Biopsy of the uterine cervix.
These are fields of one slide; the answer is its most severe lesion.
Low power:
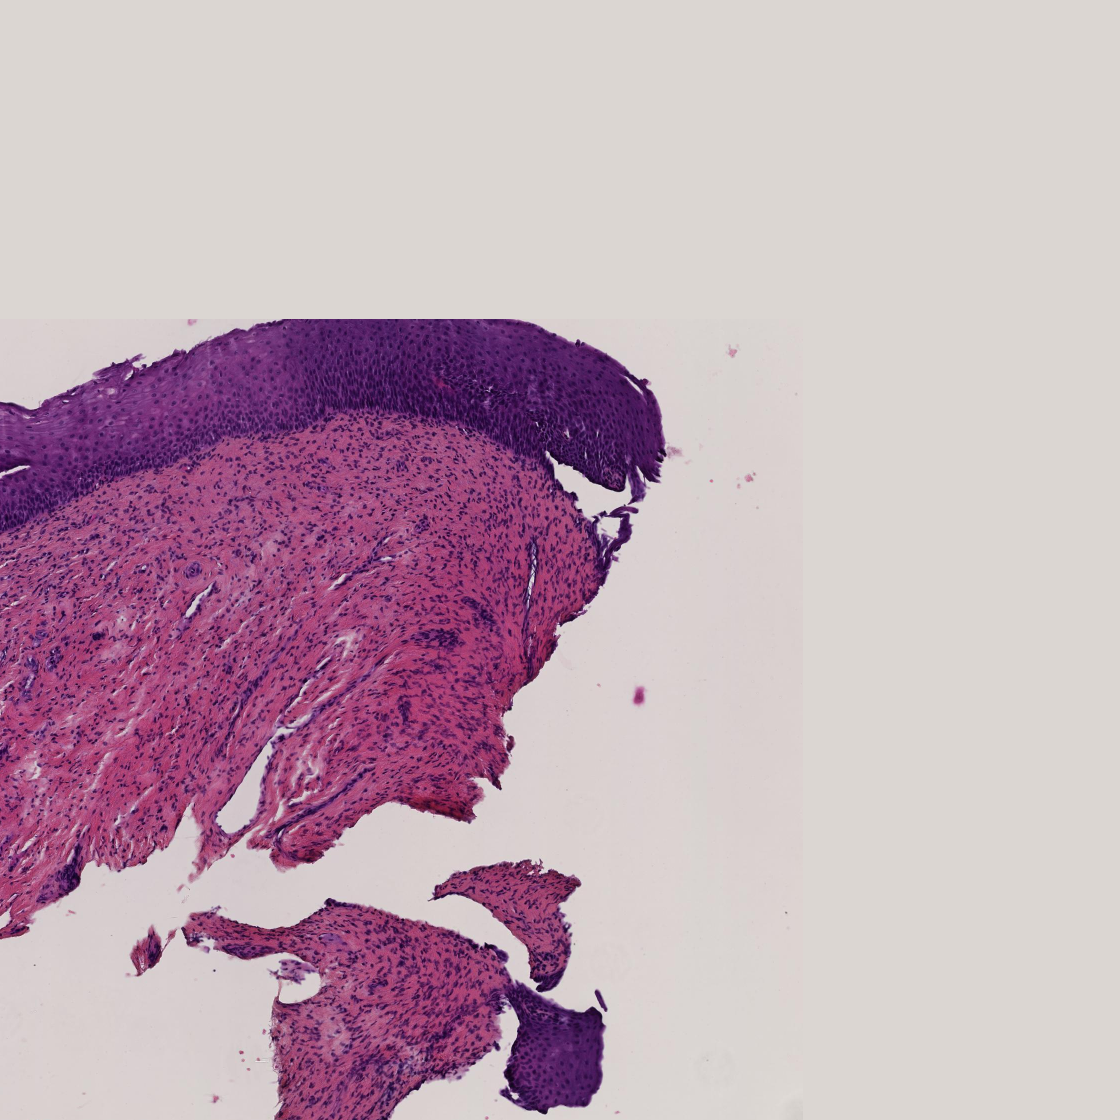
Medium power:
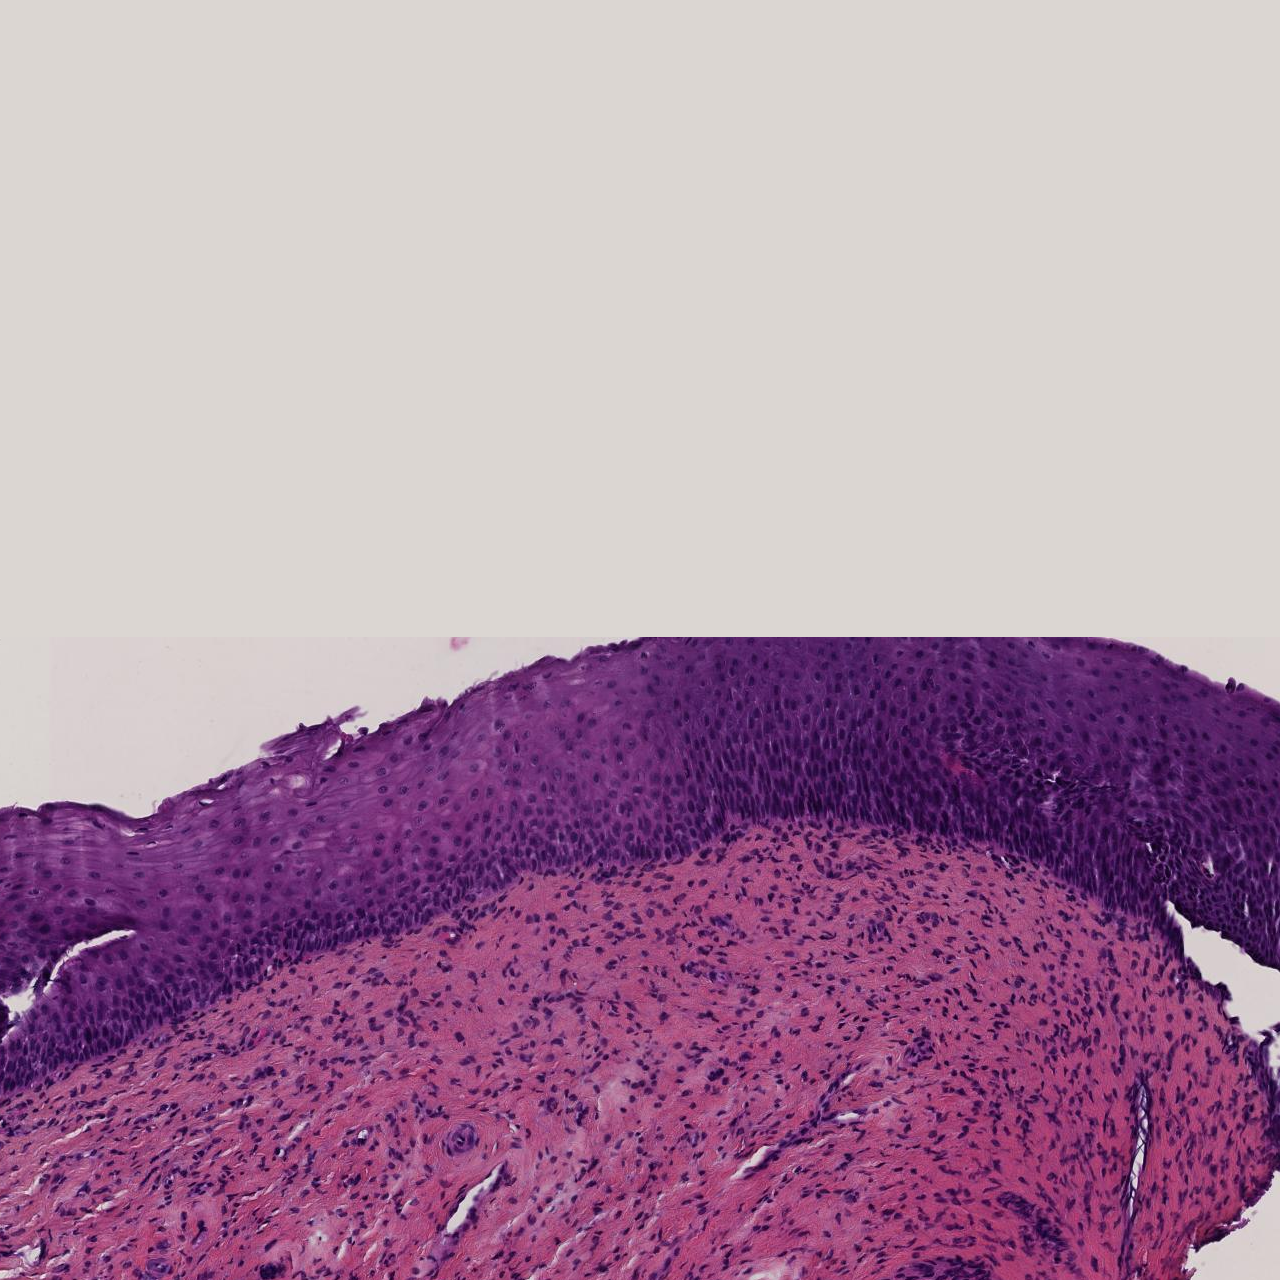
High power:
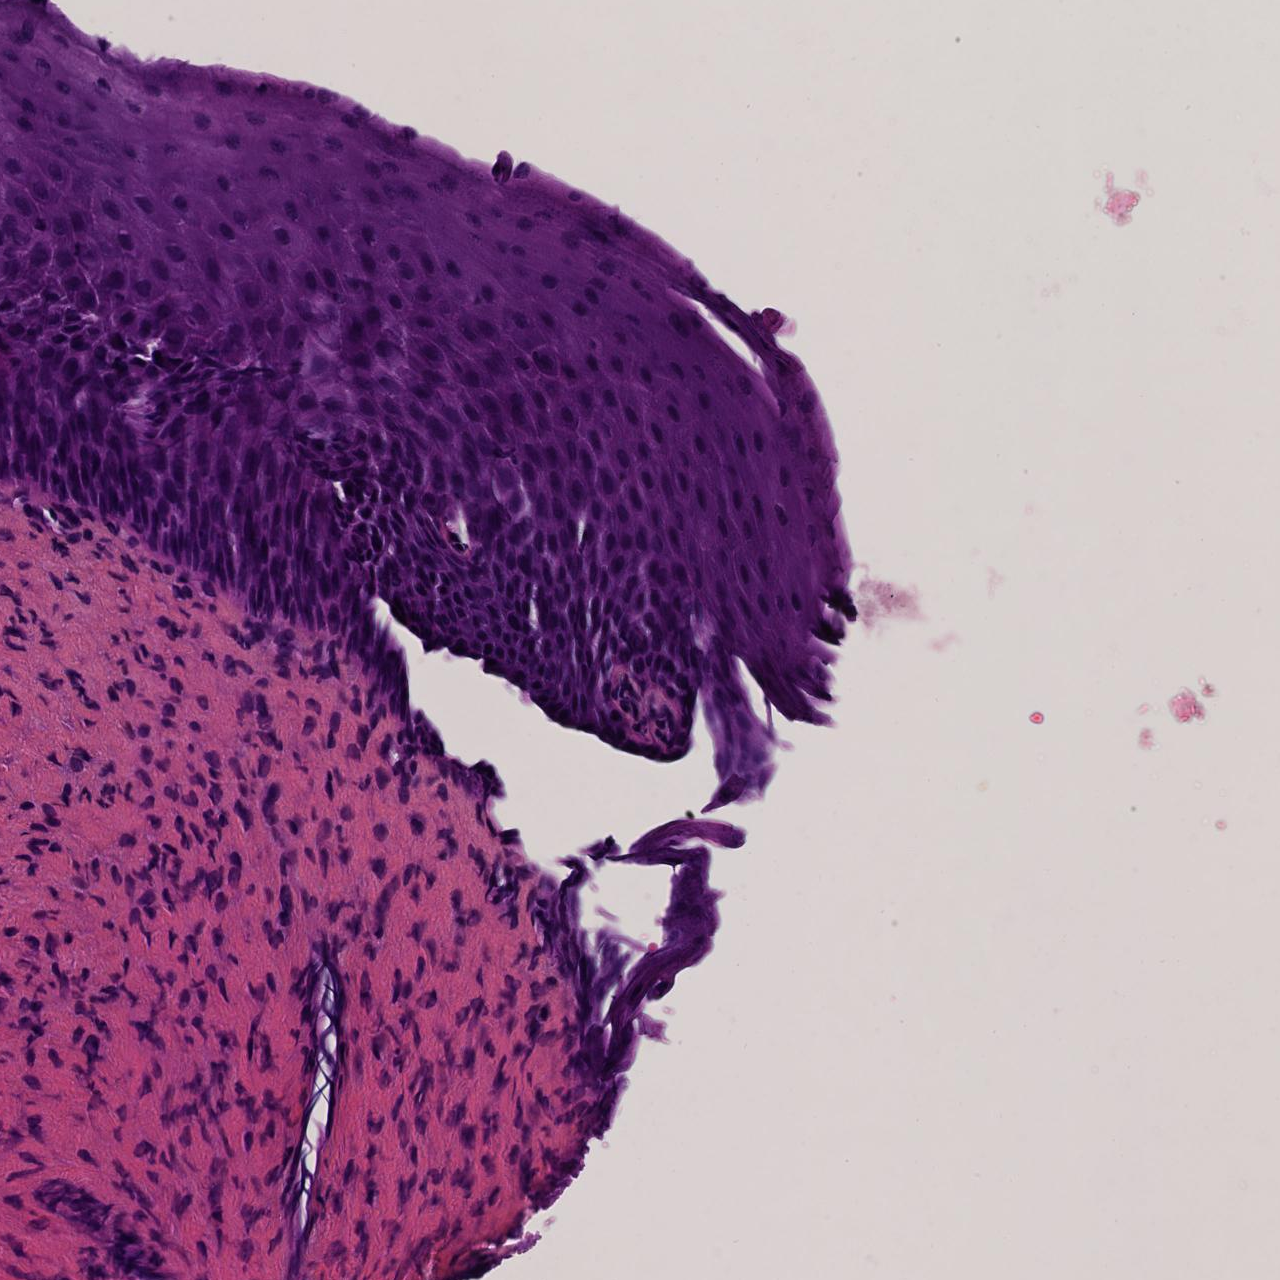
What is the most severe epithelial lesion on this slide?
Most severe finding on the slide: benign (normal or subnormal).